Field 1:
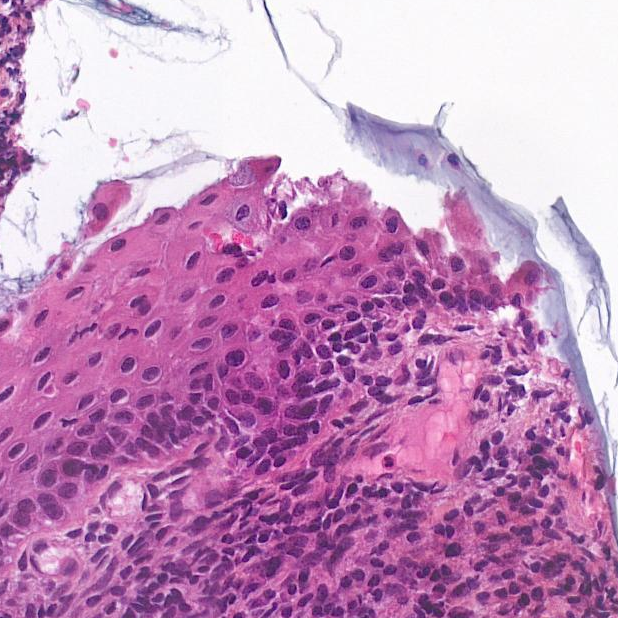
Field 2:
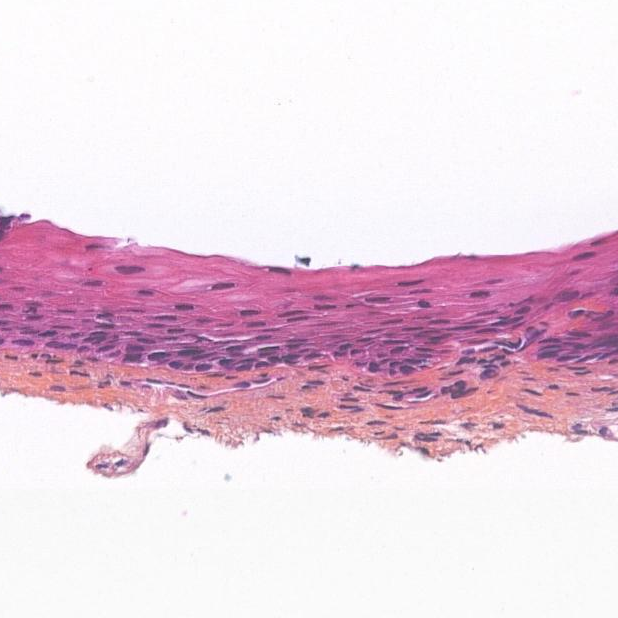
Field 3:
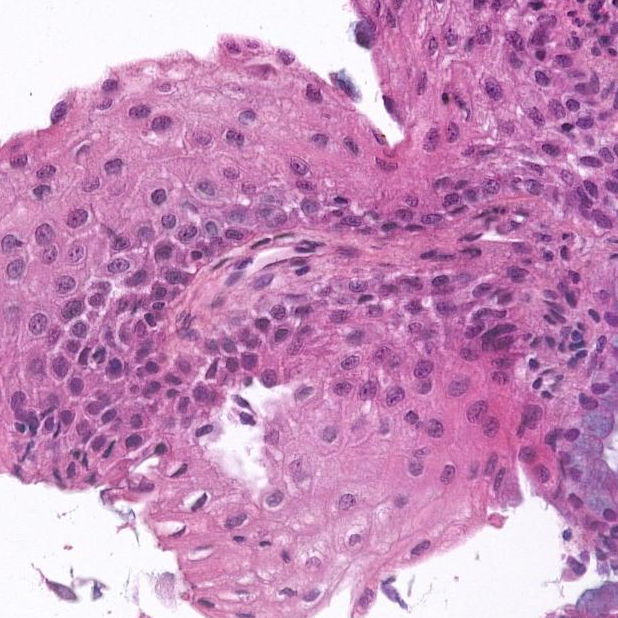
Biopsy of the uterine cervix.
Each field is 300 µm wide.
Field 1: benign.
Field 2: benign.
Field 3: benign.